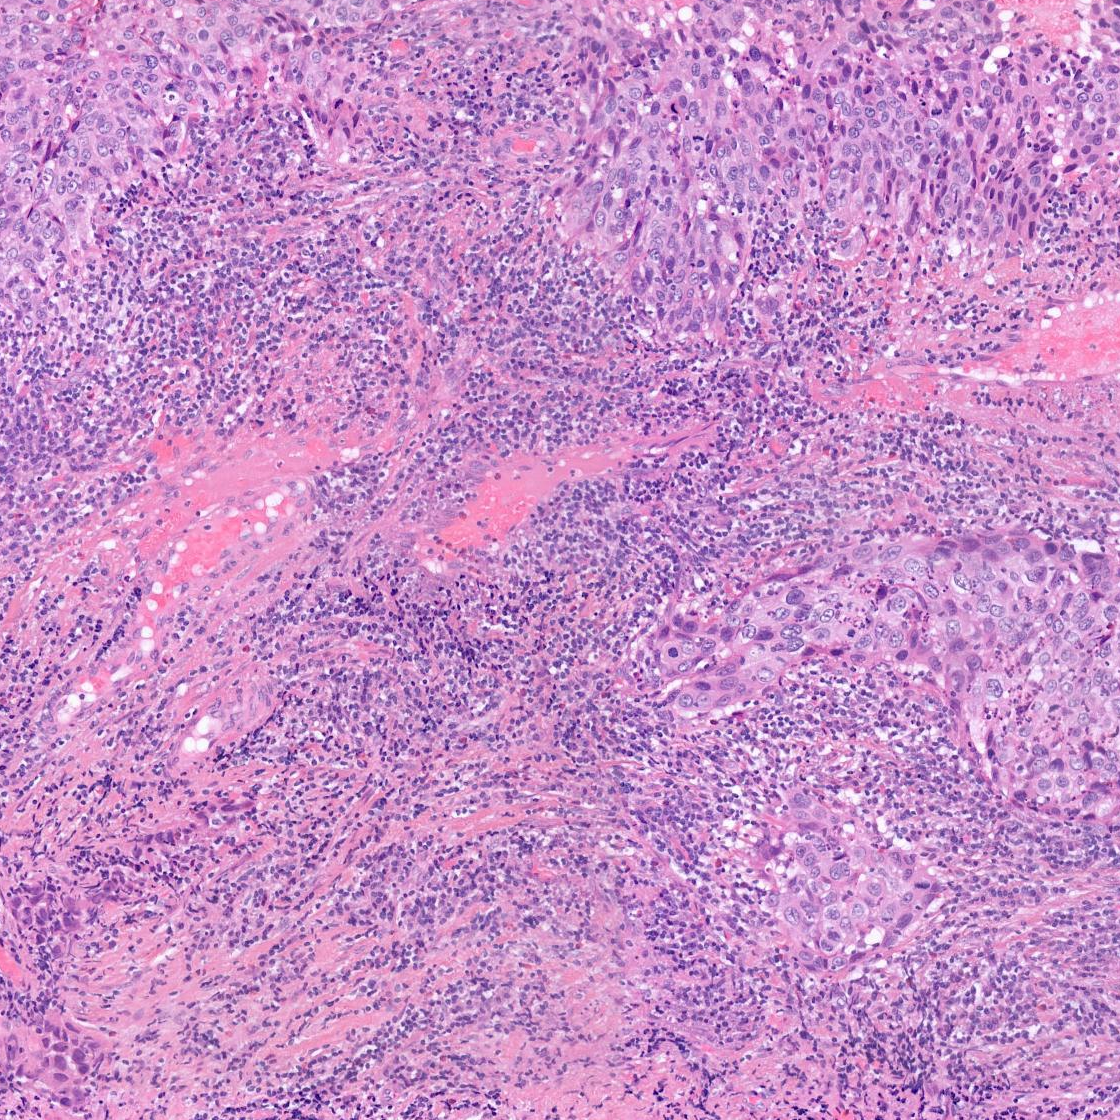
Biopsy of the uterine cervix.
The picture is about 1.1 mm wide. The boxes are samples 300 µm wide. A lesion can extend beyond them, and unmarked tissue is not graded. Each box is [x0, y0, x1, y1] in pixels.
Invasive cancer (squamous carcinoma): [526, 526, 836, 836]